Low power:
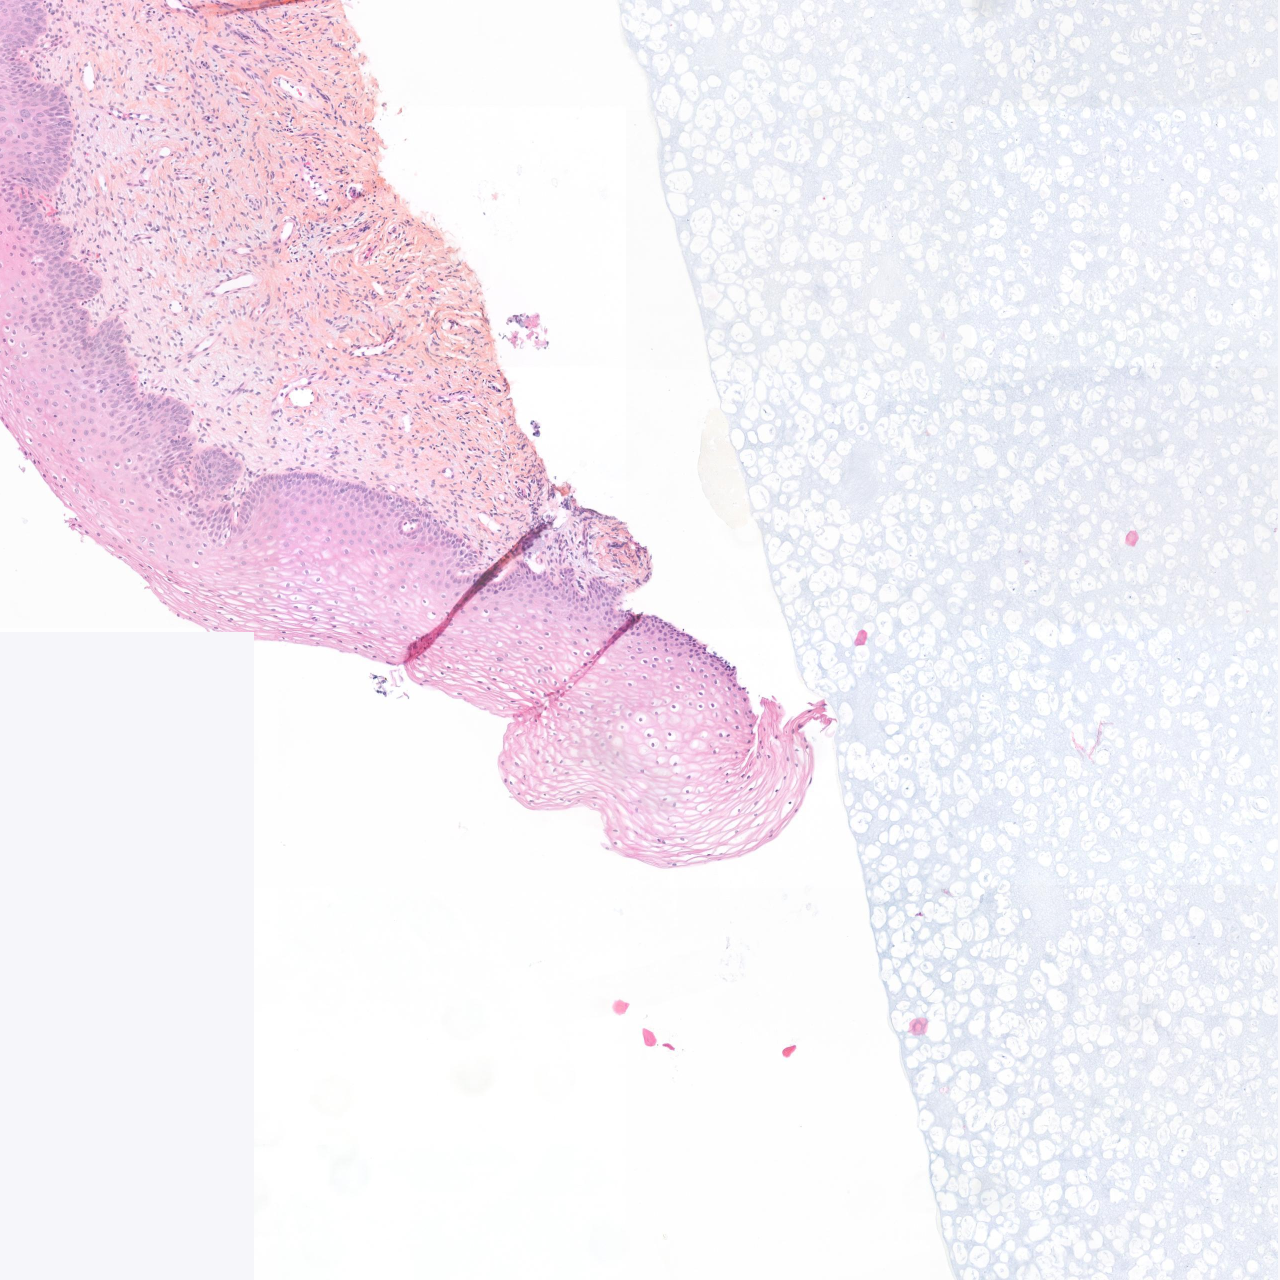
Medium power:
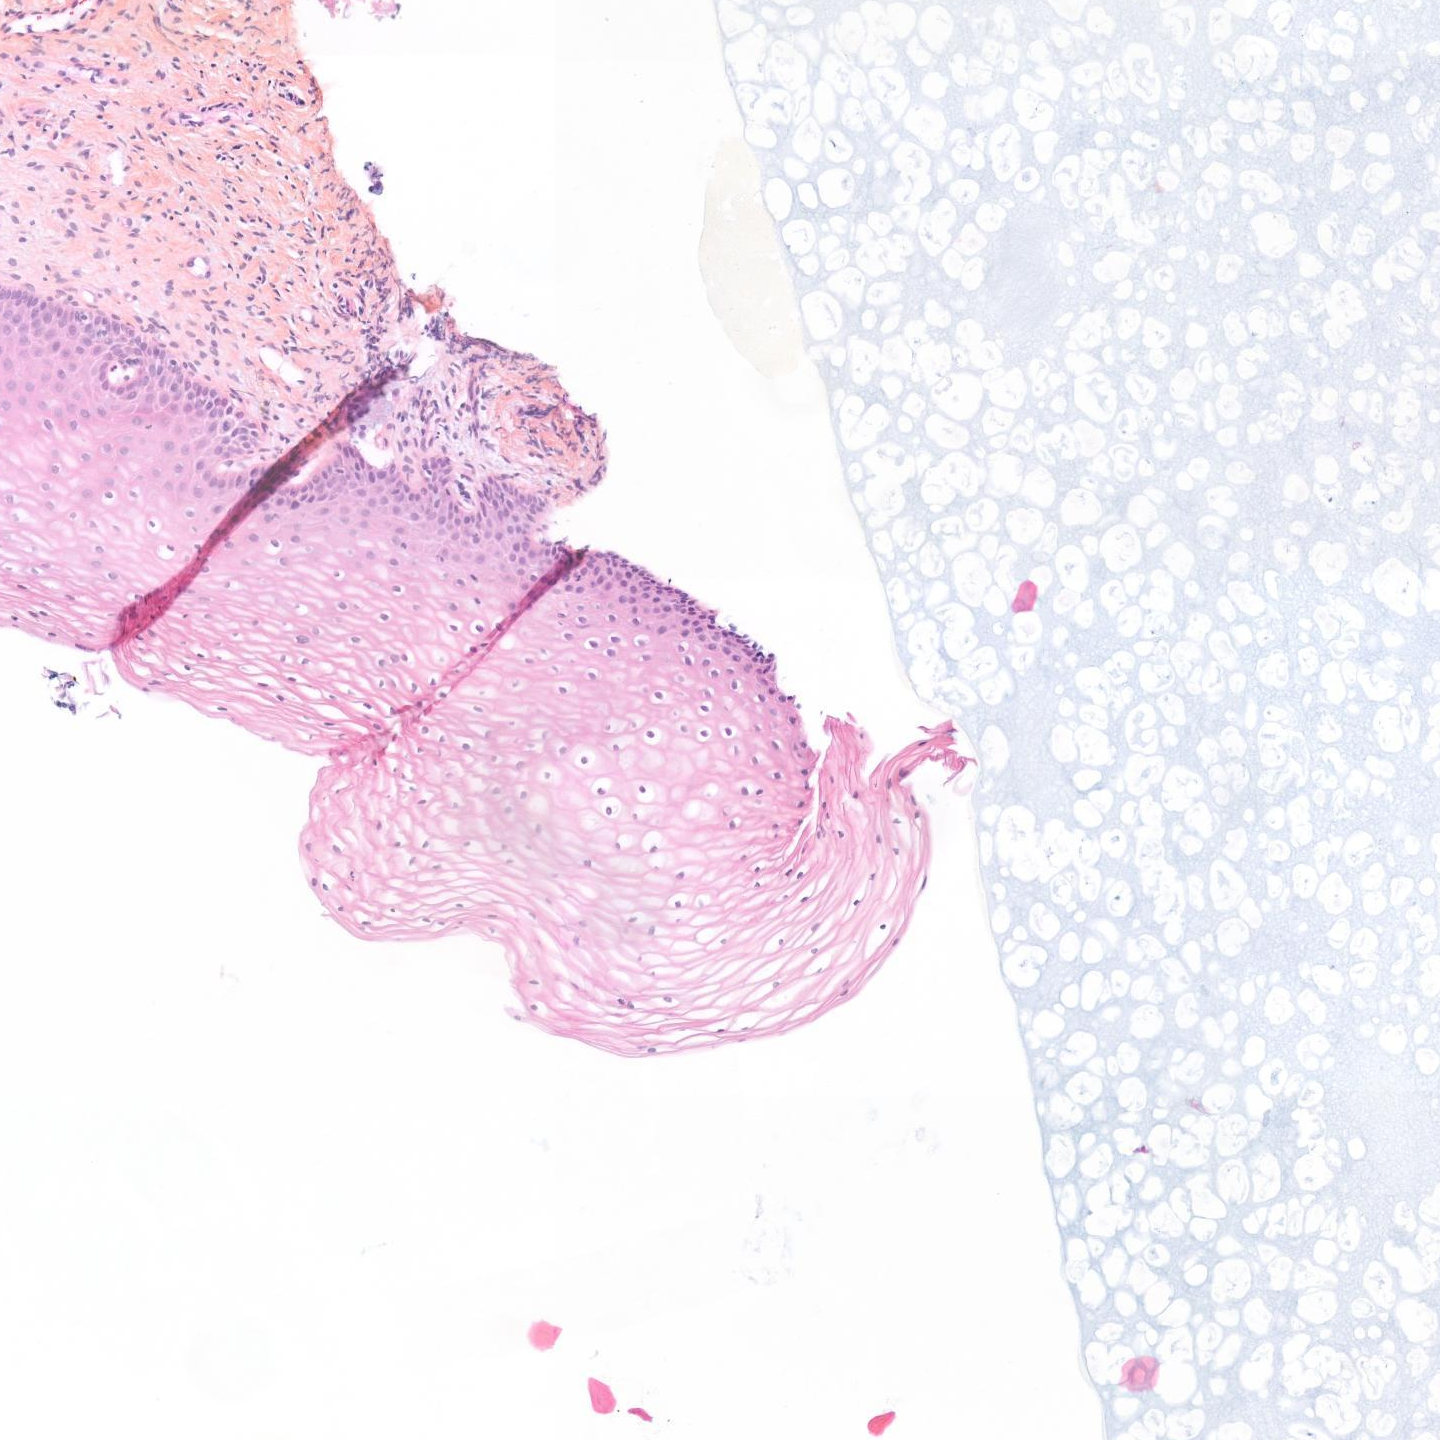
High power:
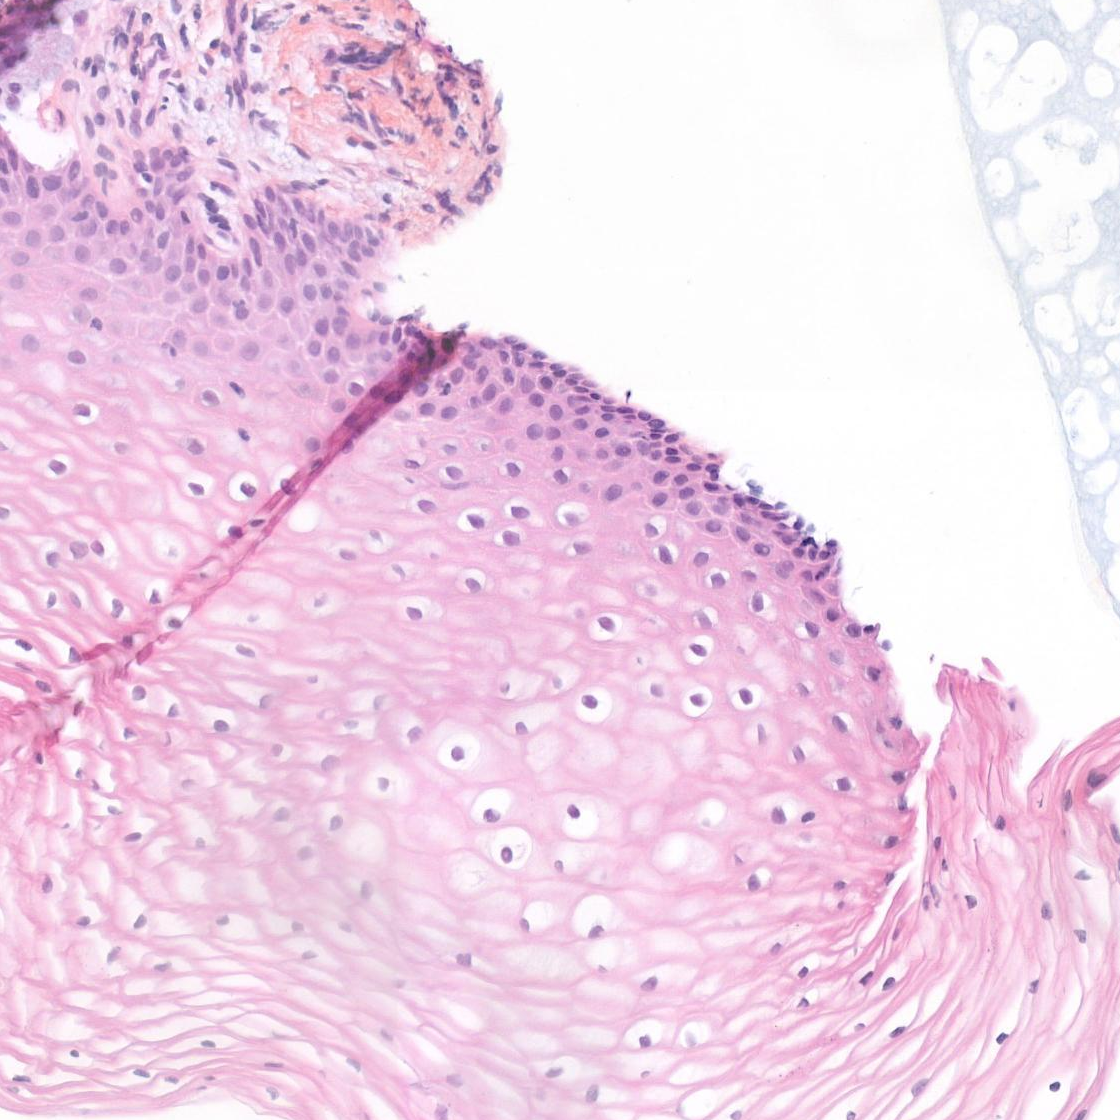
Cervical biopsy.
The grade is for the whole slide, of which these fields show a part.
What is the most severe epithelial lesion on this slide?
Slide grade: LSIL (low-grade squamous intraepithelial lesion).